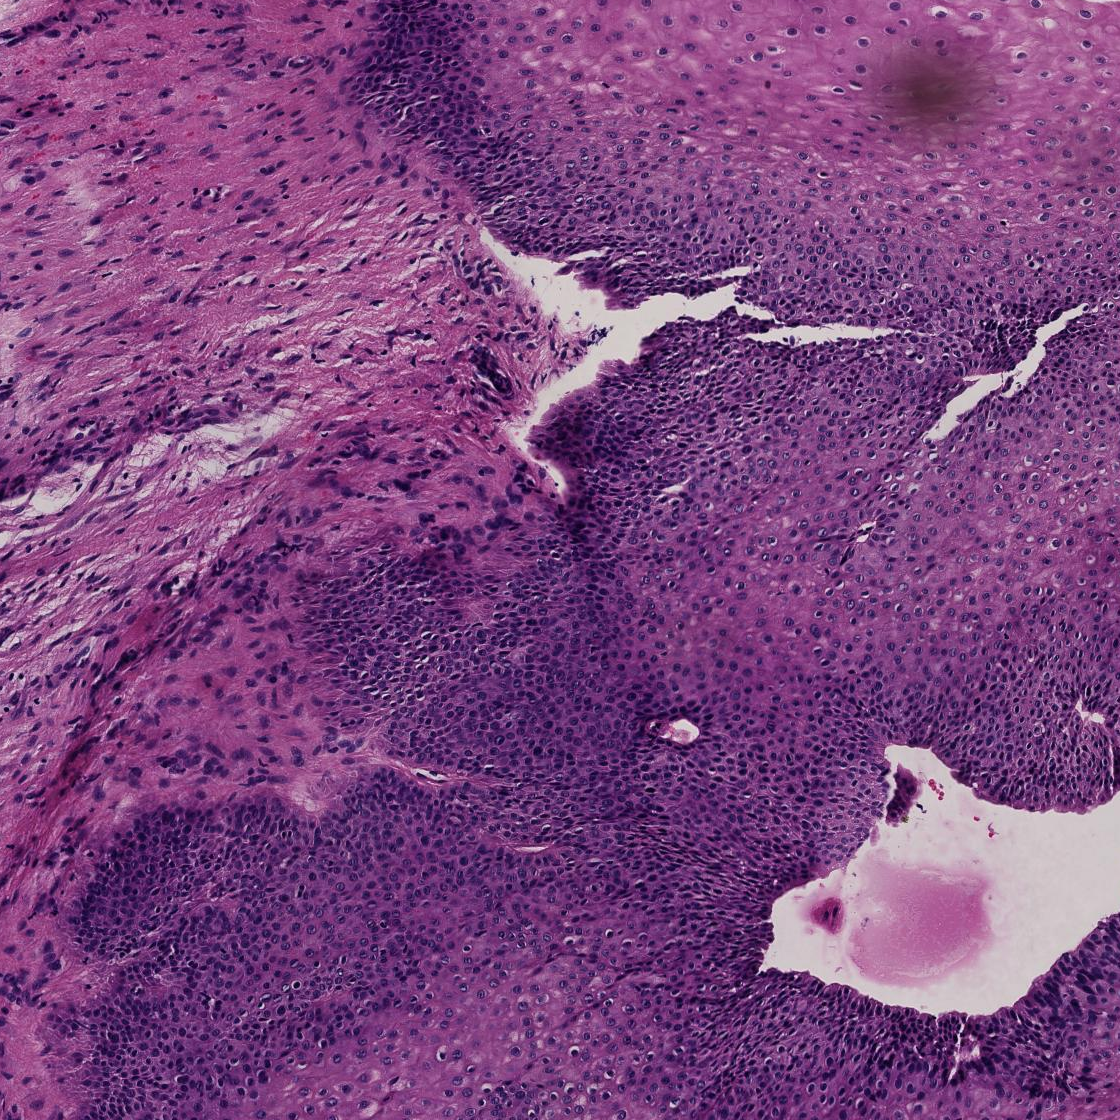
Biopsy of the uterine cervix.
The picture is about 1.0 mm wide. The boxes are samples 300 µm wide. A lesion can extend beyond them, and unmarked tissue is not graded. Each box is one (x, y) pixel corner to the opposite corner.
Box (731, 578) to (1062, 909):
Low-grade squamous intraepithelial lesion.